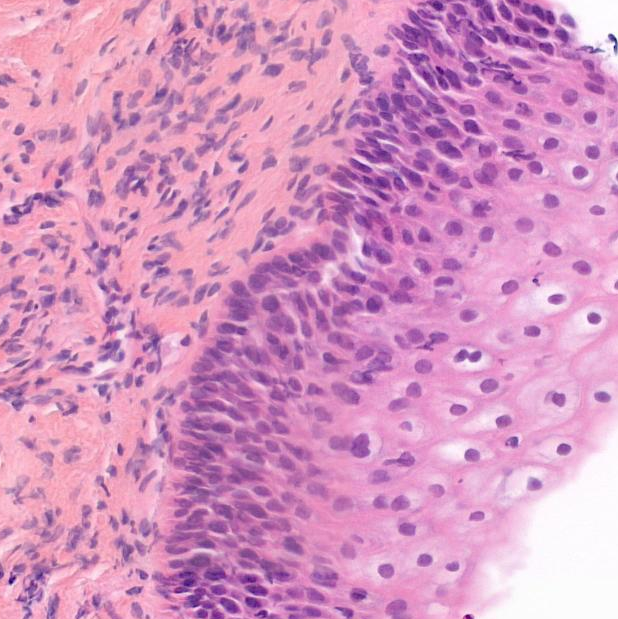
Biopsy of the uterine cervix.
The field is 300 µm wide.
Low-grade squamous intraepithelial lesion.